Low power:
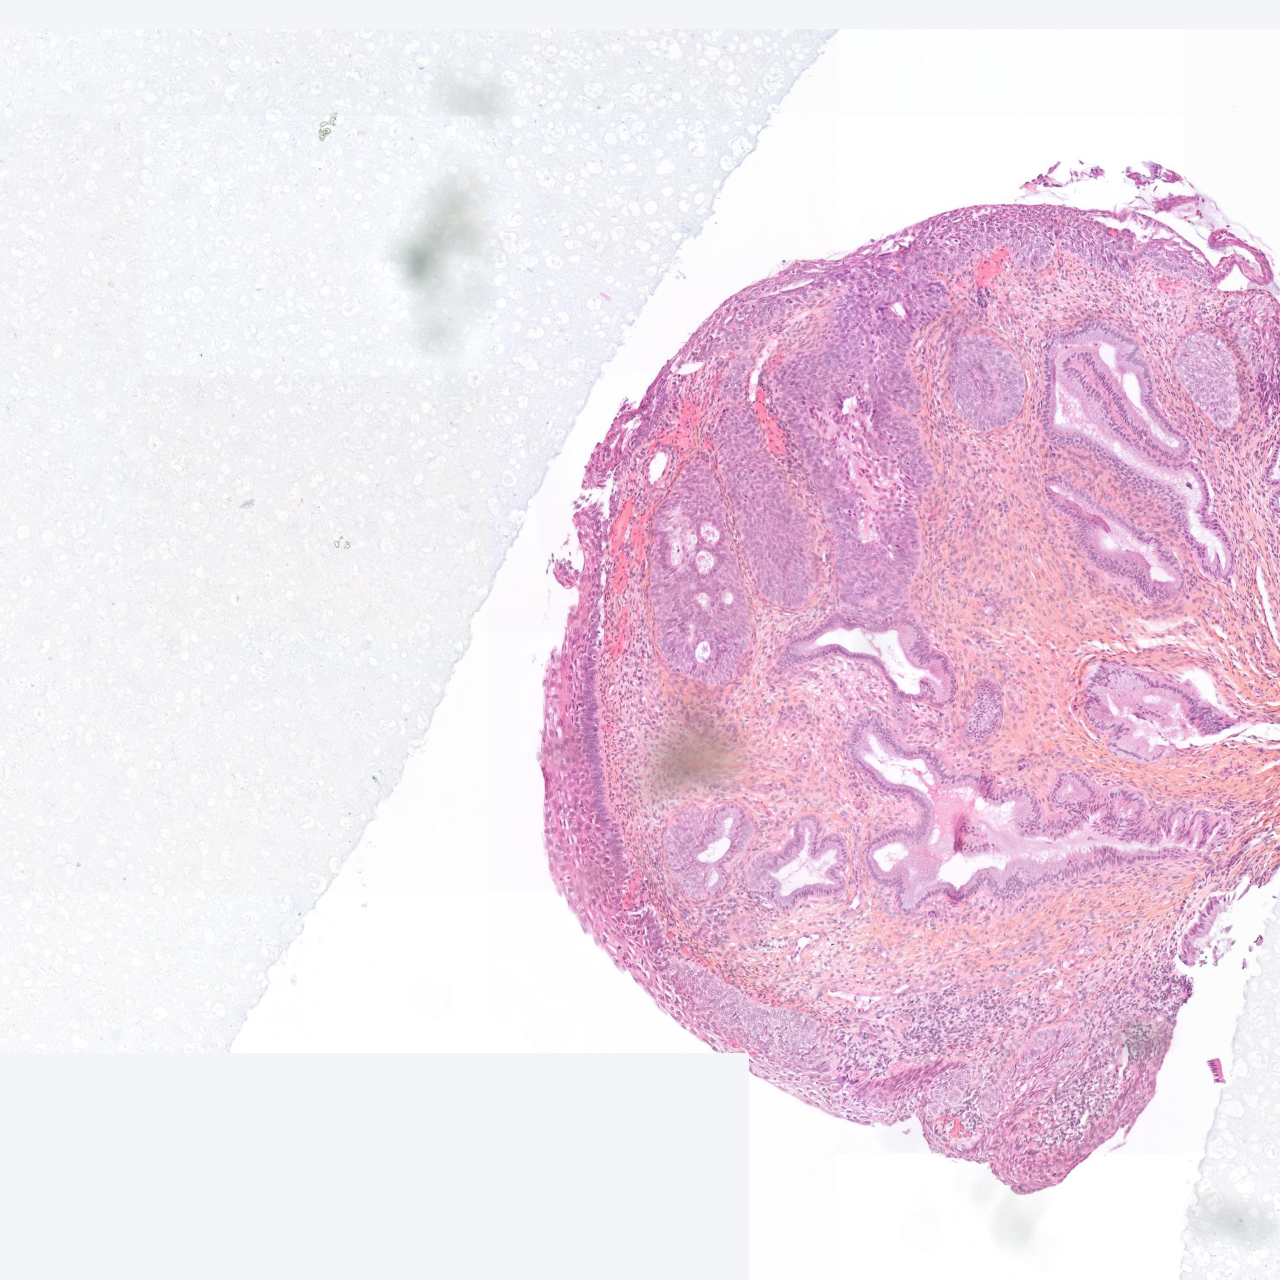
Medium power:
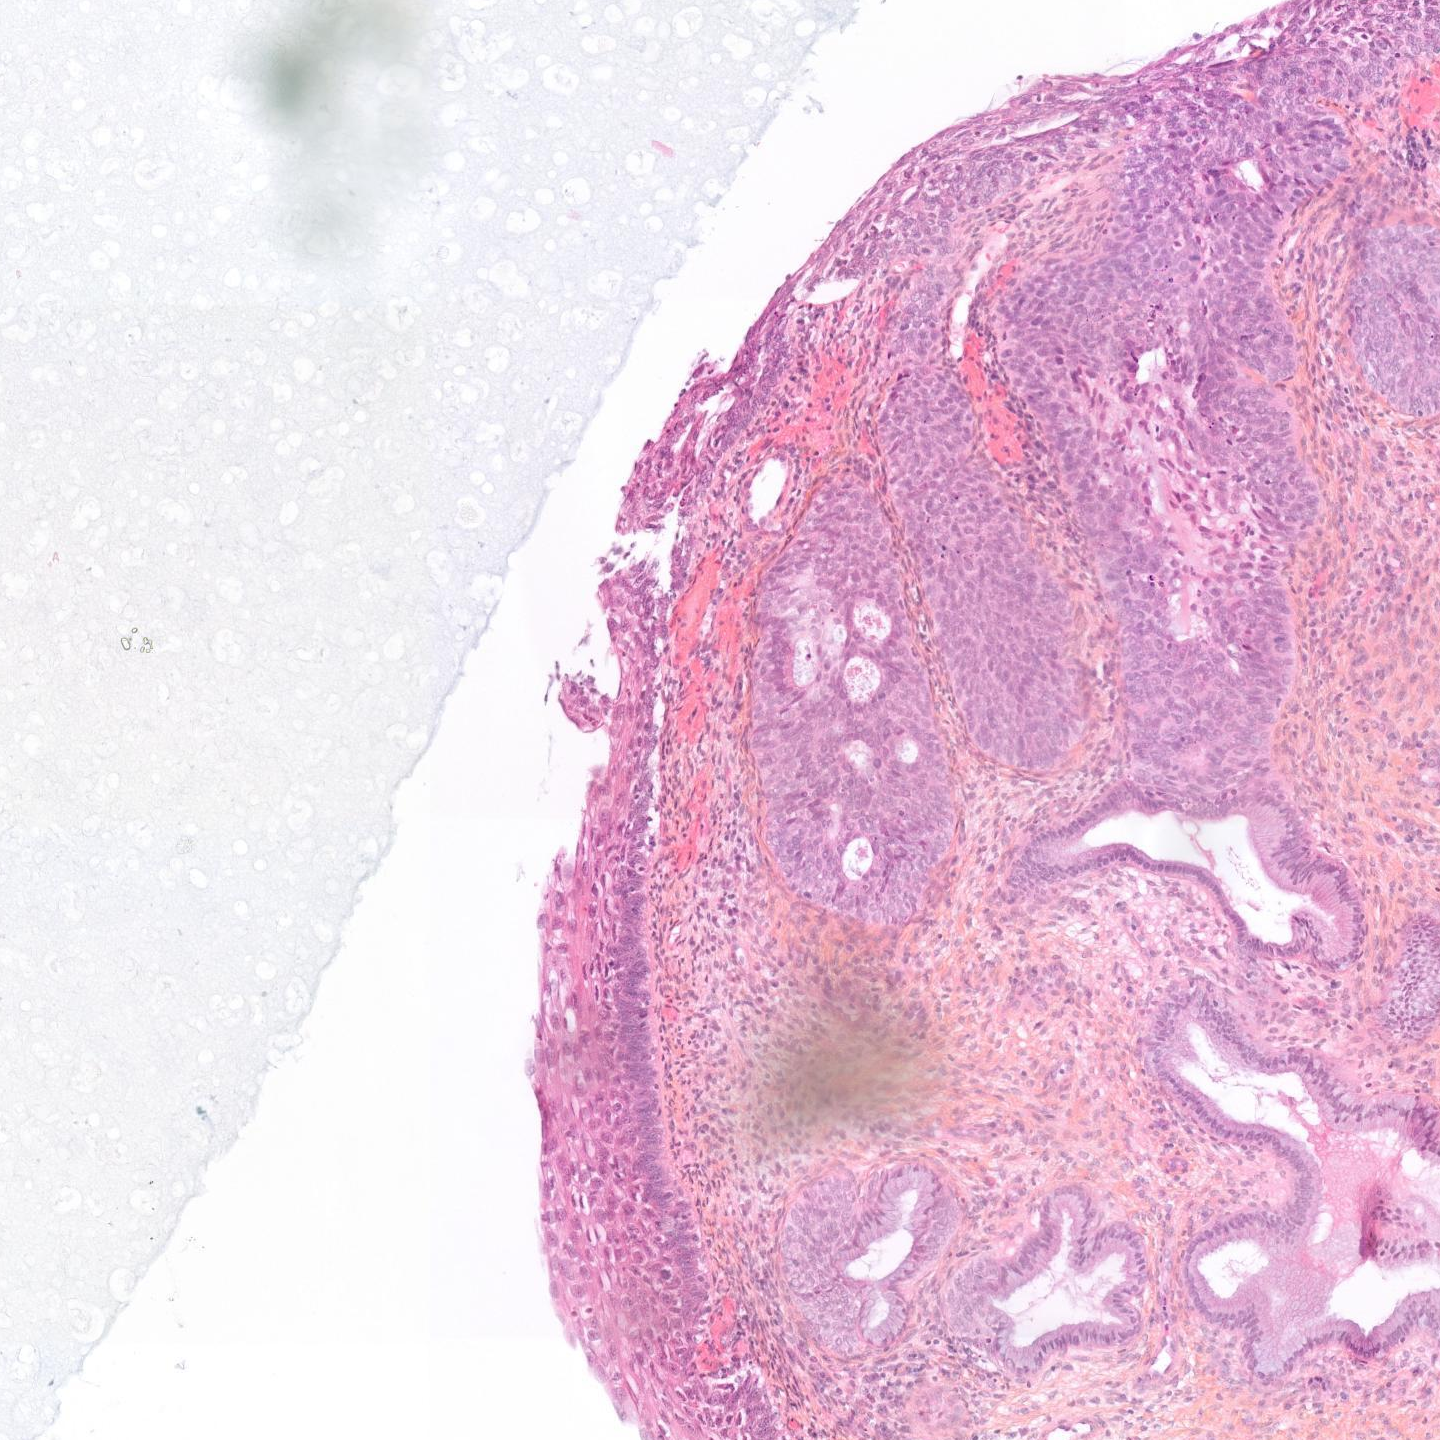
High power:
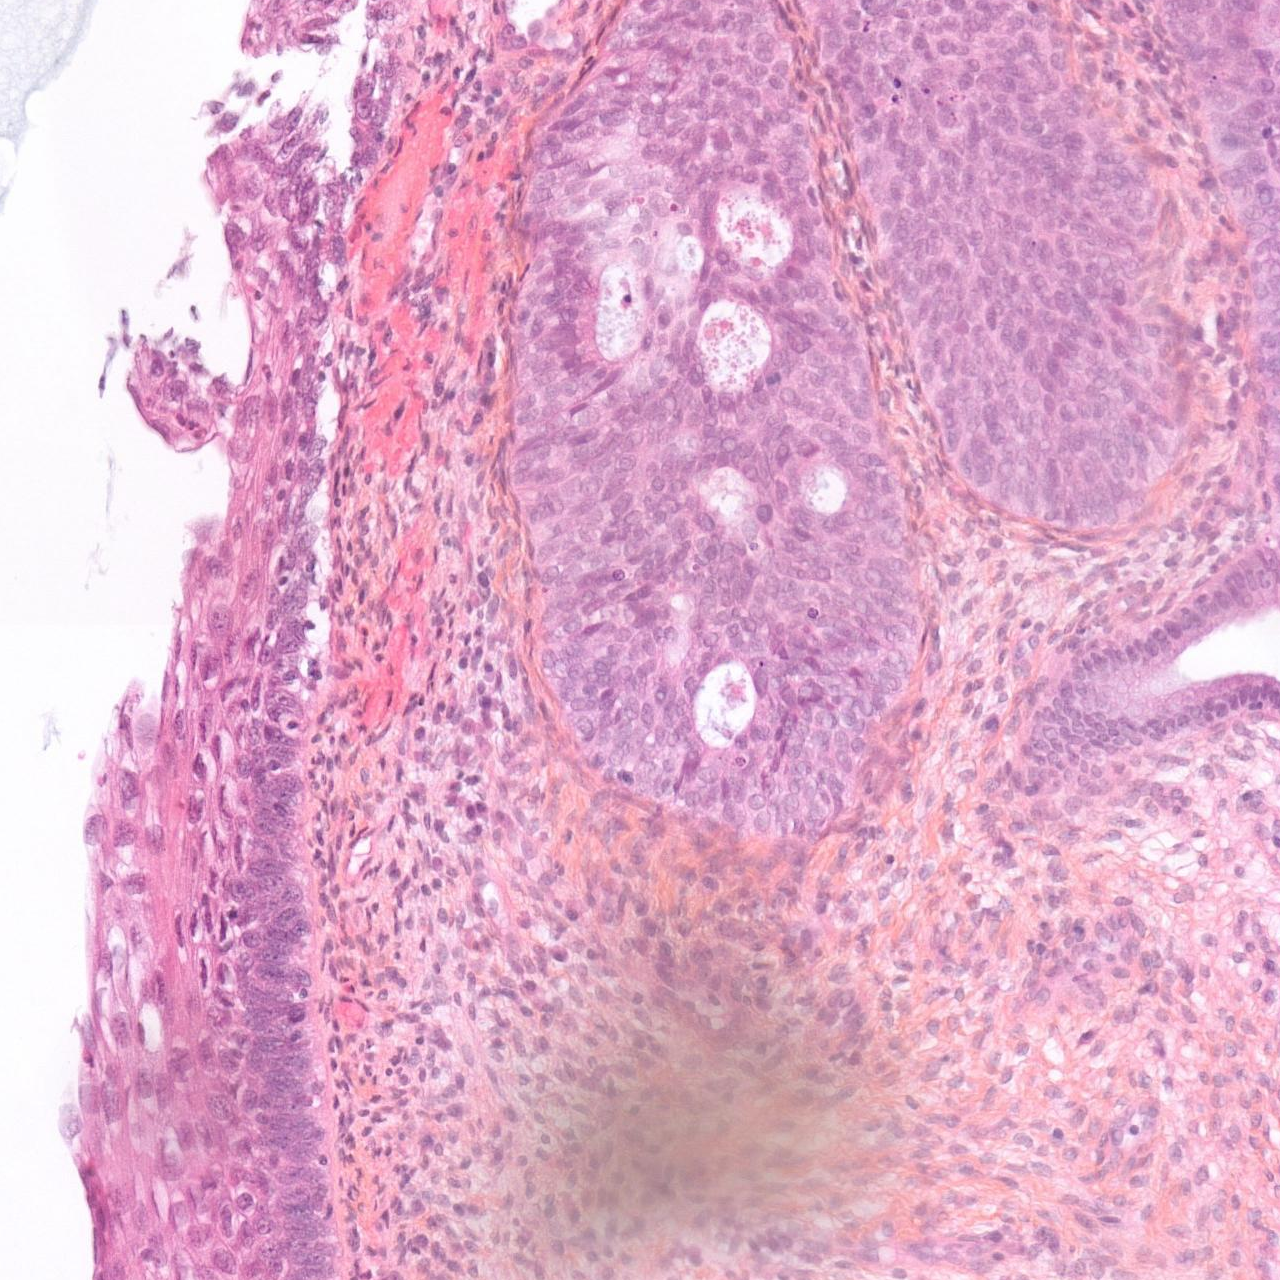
Biopsy of the uterine cervix.
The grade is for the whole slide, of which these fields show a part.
HSIL (high-grade squamous intraepithelial lesion).